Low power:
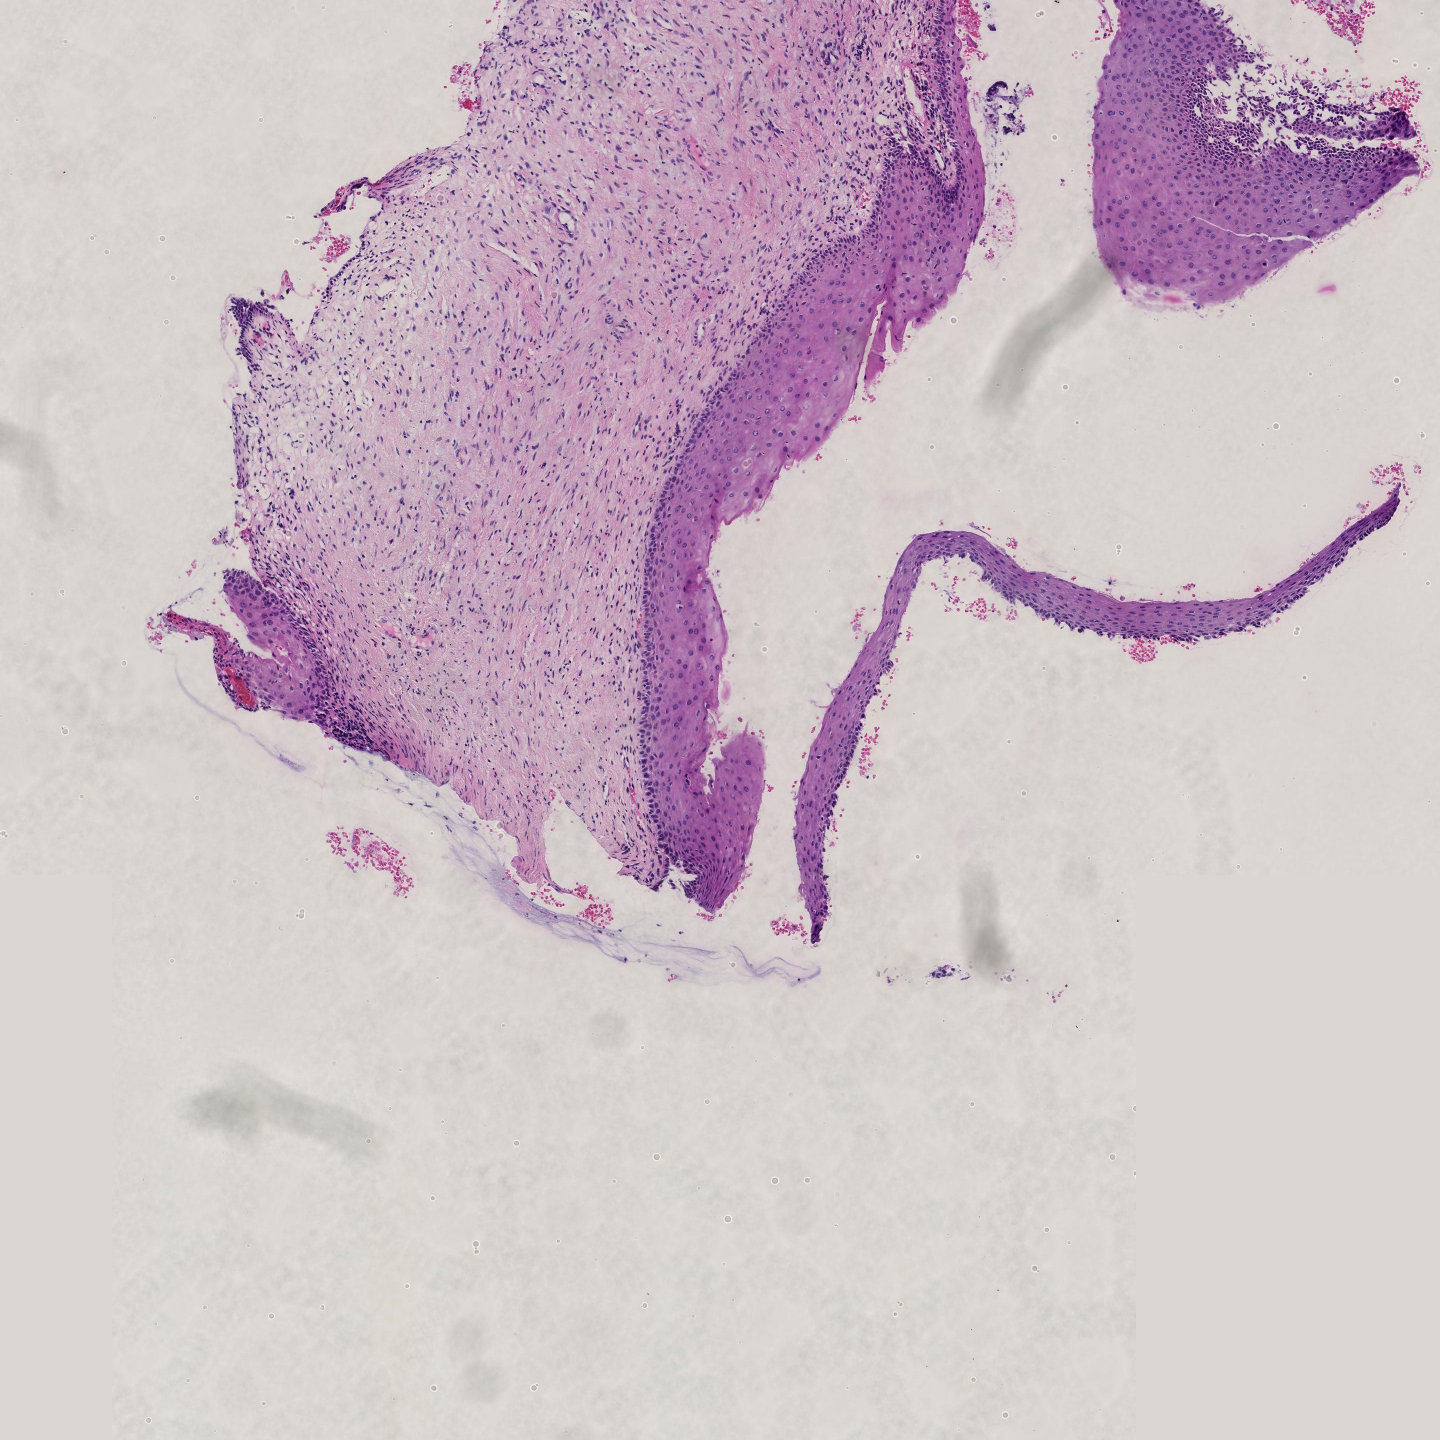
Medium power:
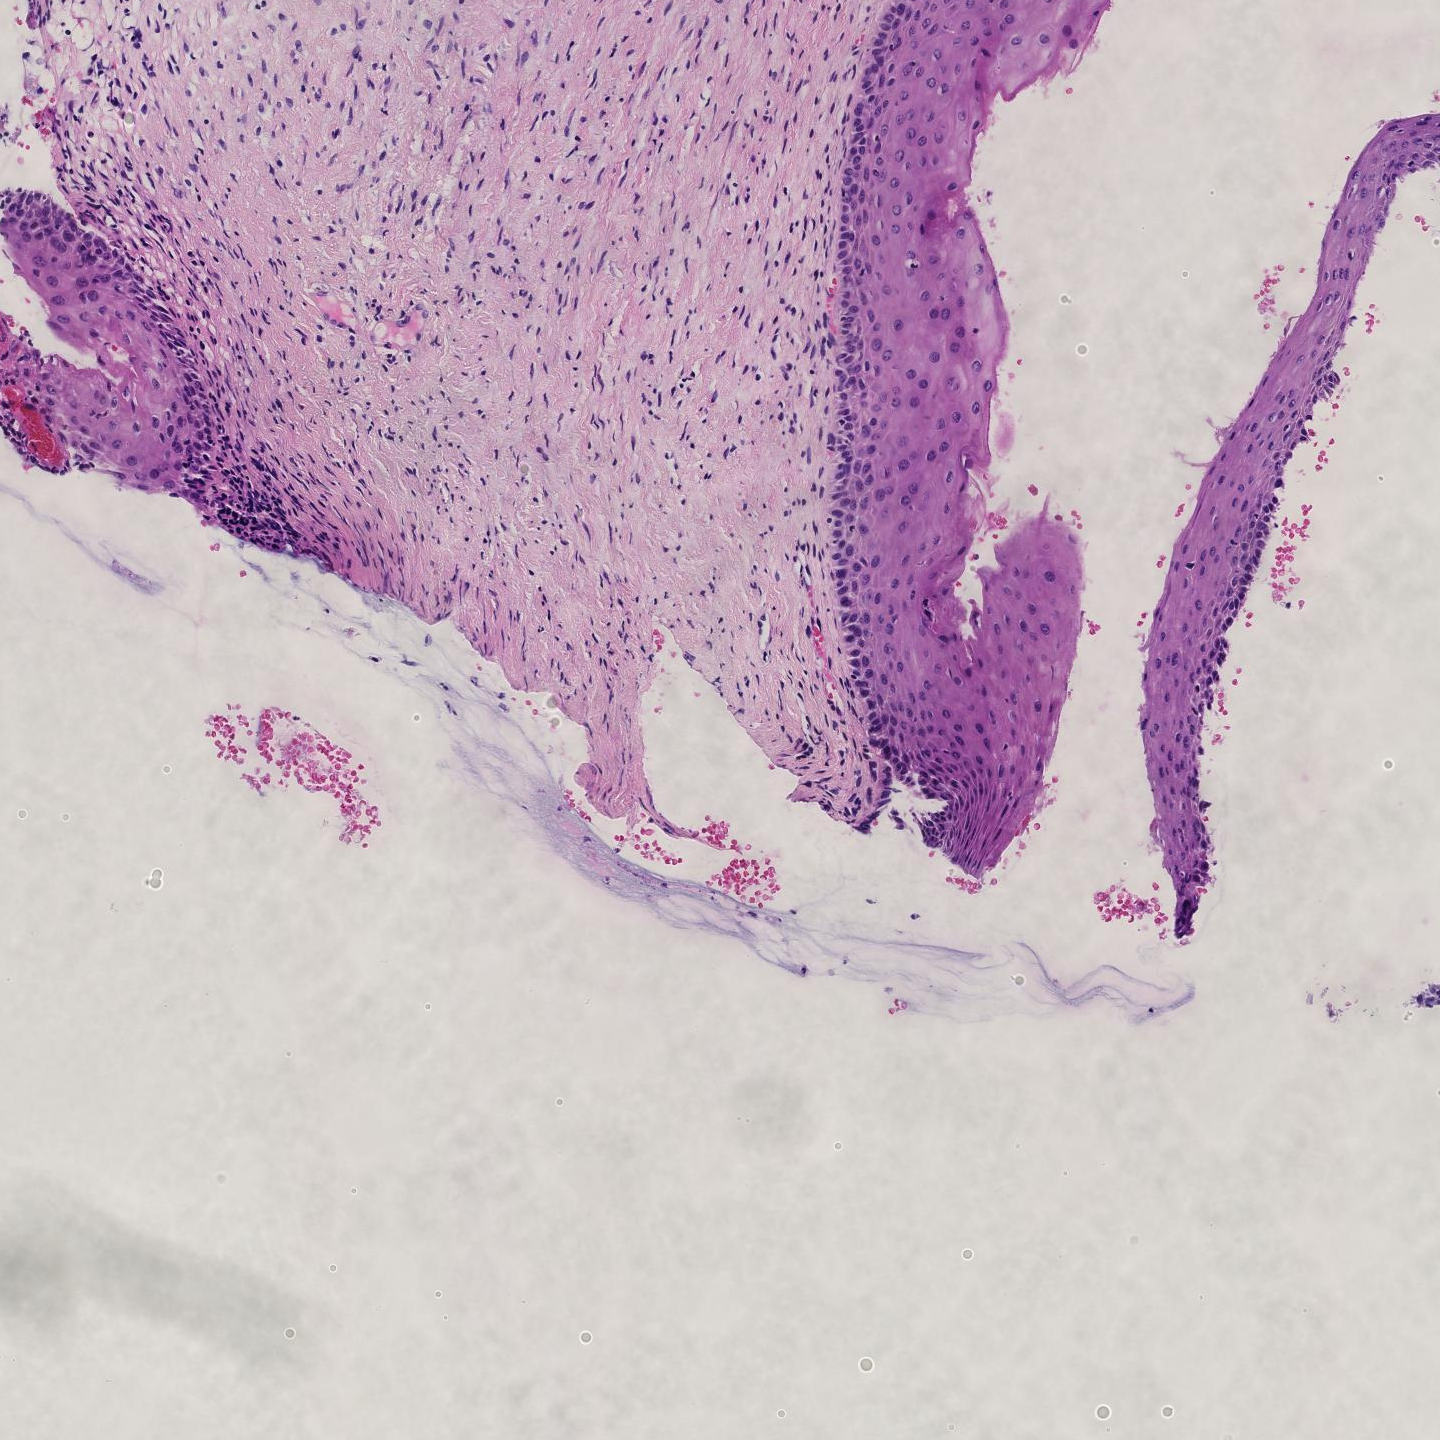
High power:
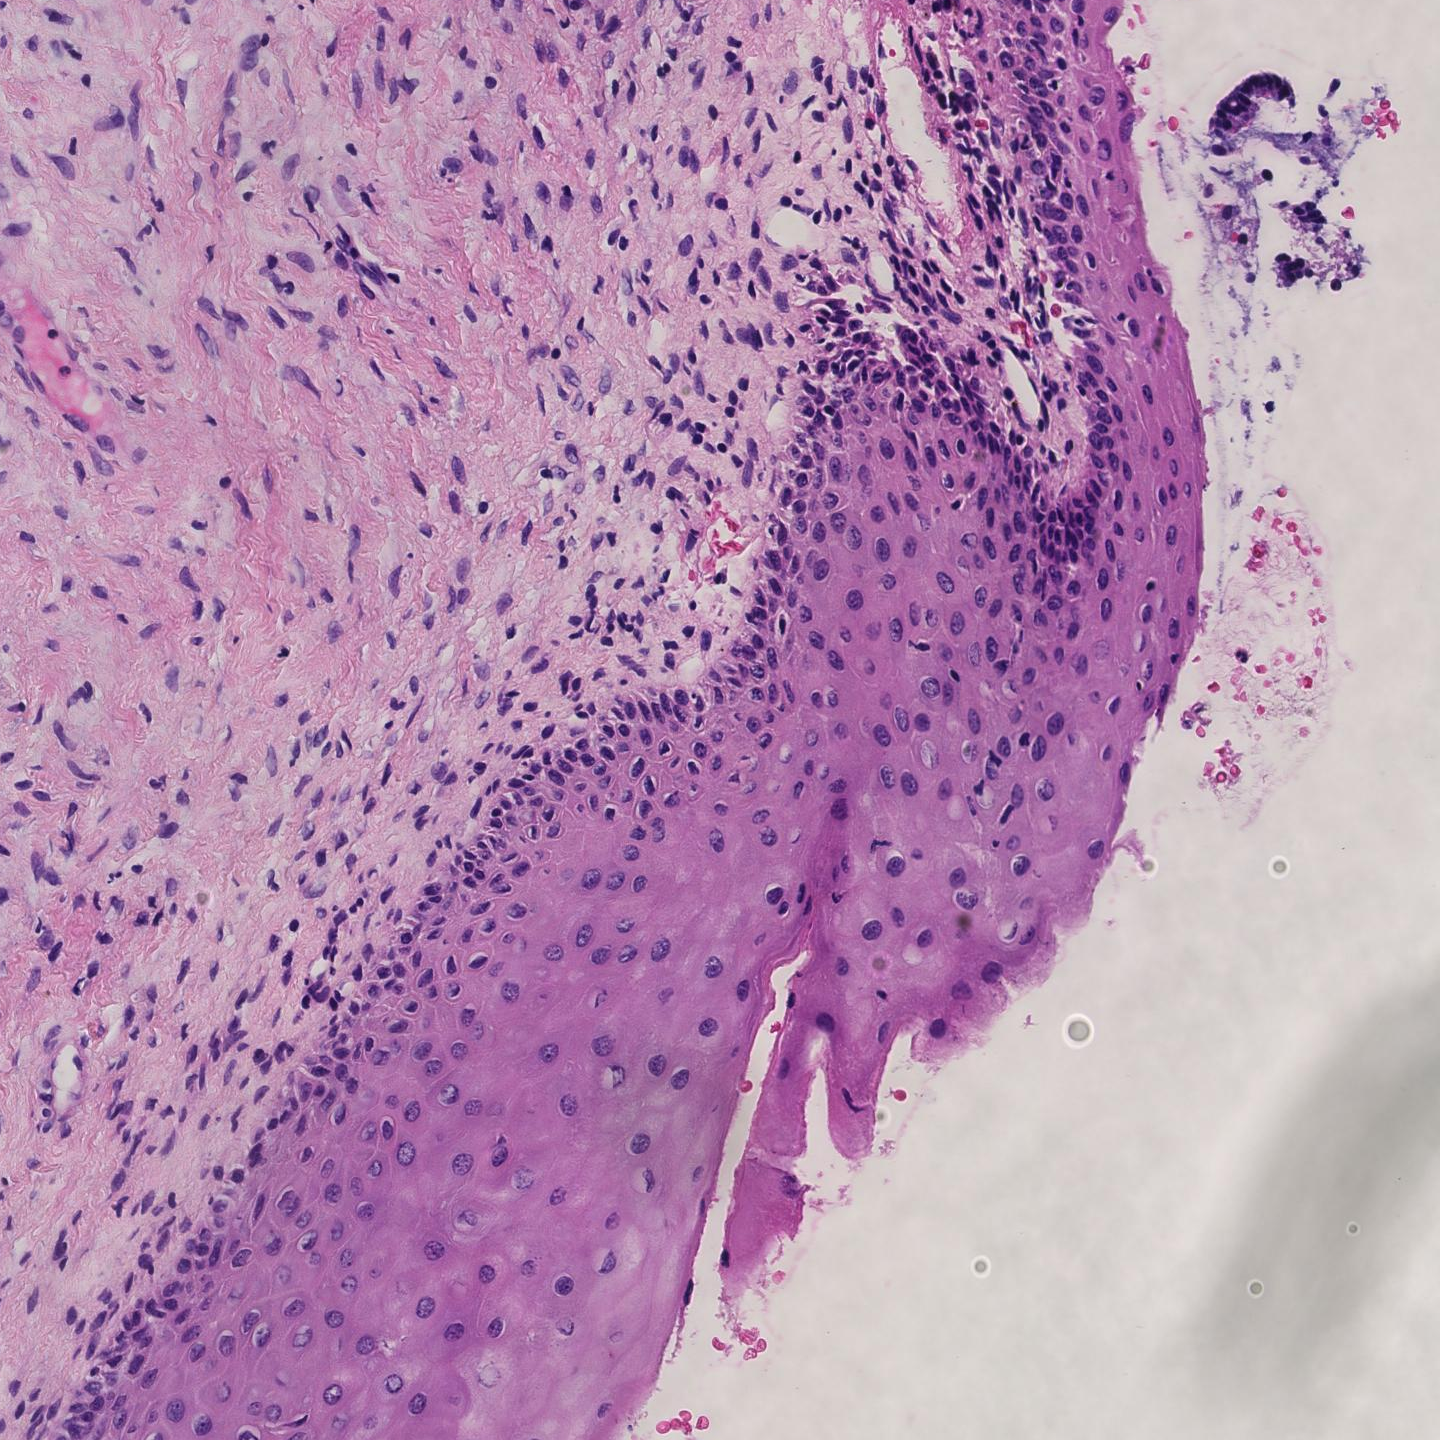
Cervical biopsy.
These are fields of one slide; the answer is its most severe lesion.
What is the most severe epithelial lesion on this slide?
Most severe finding on the slide: benign (normal or subnormal).